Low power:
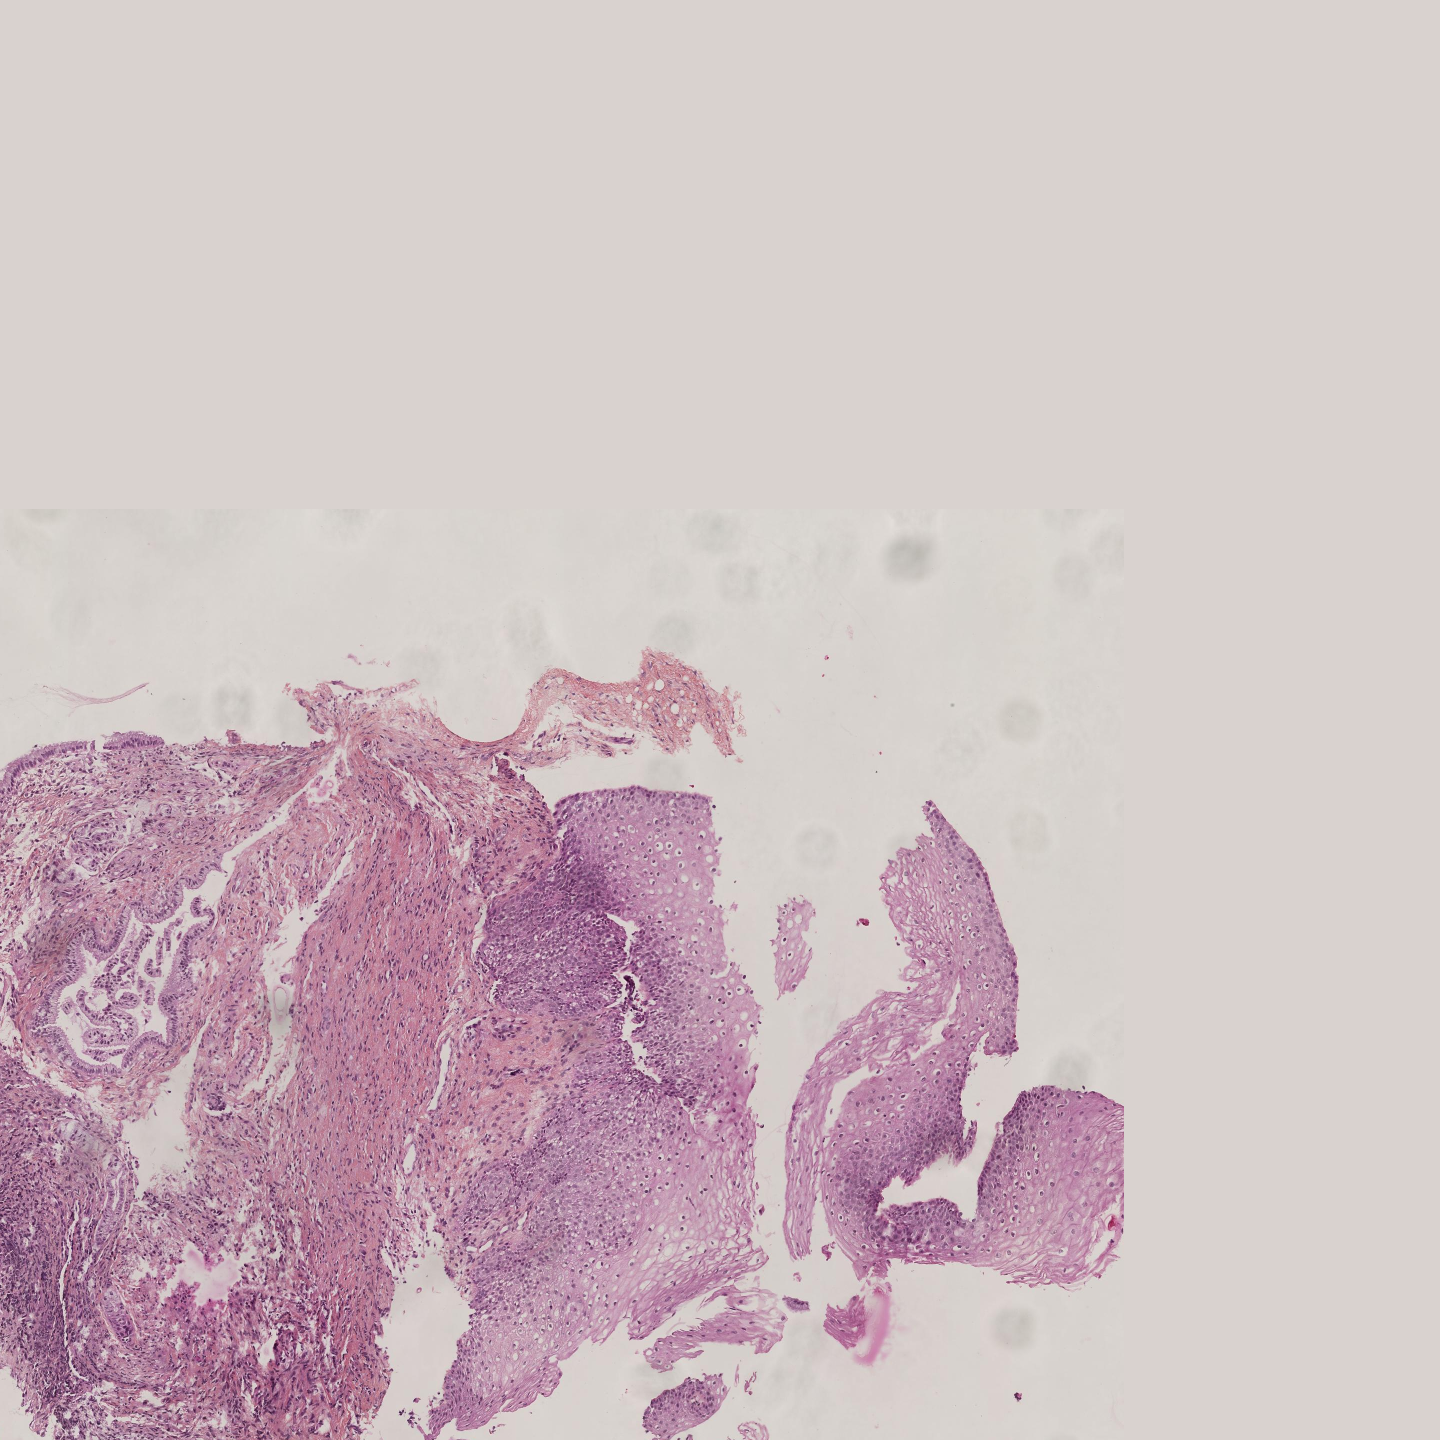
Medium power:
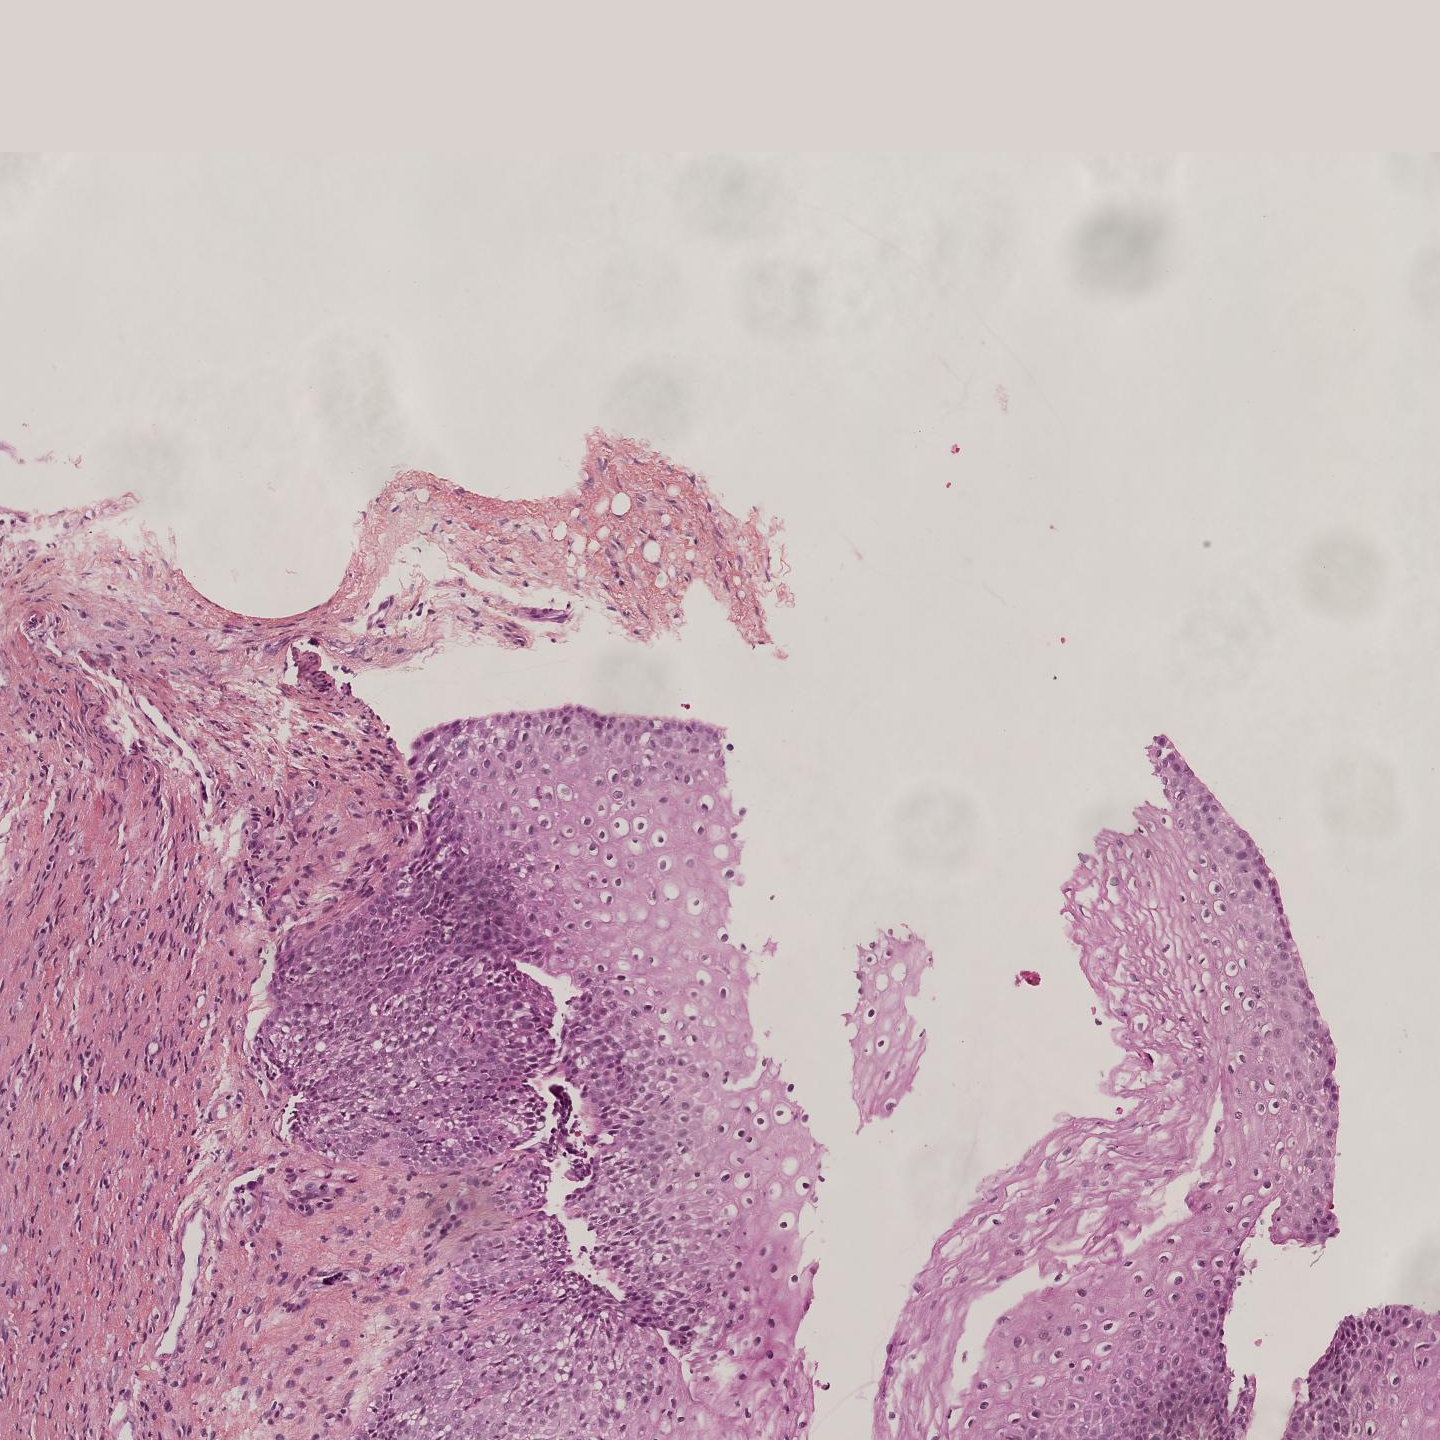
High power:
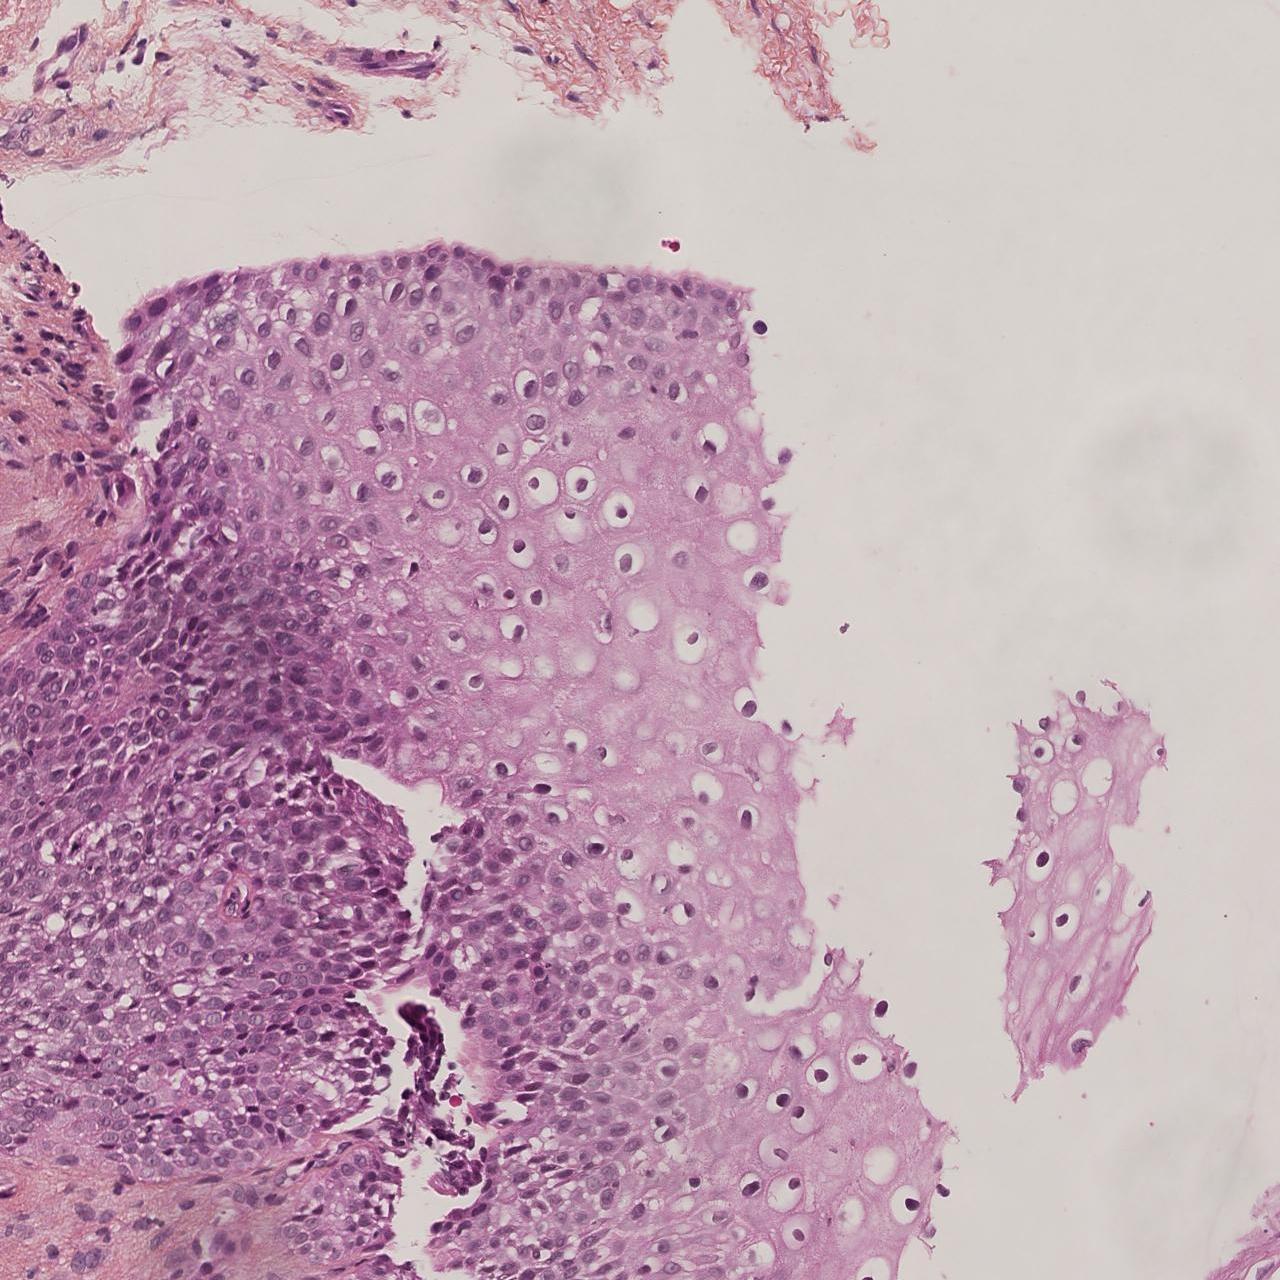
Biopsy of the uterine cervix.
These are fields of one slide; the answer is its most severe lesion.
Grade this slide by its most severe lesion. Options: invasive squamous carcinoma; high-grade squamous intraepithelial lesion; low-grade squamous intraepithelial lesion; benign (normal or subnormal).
Low-grade squamous intraepithelial lesion.